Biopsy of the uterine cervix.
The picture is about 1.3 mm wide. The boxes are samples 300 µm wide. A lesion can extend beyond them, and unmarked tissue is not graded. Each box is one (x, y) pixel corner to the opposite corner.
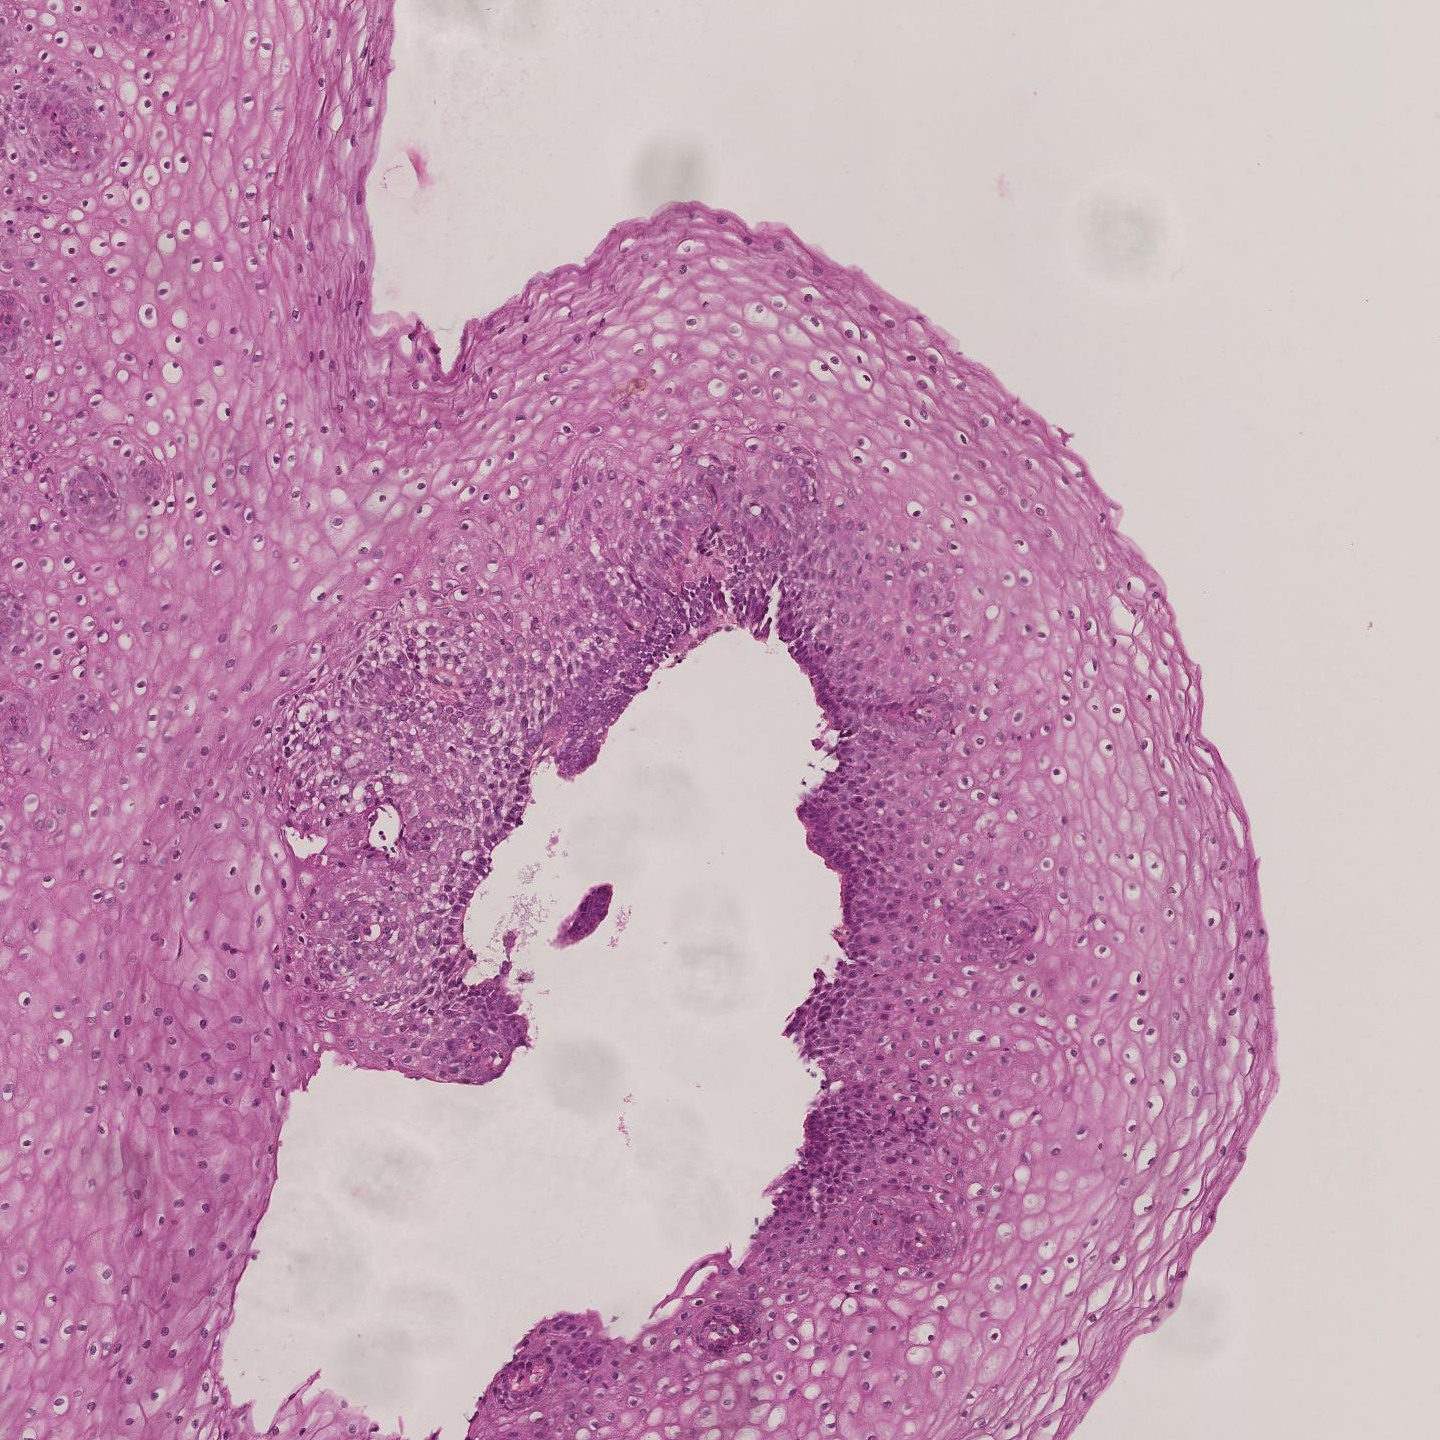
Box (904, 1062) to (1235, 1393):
Benign (normal or subnormal).
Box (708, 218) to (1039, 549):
Benign (normal or subnormal).